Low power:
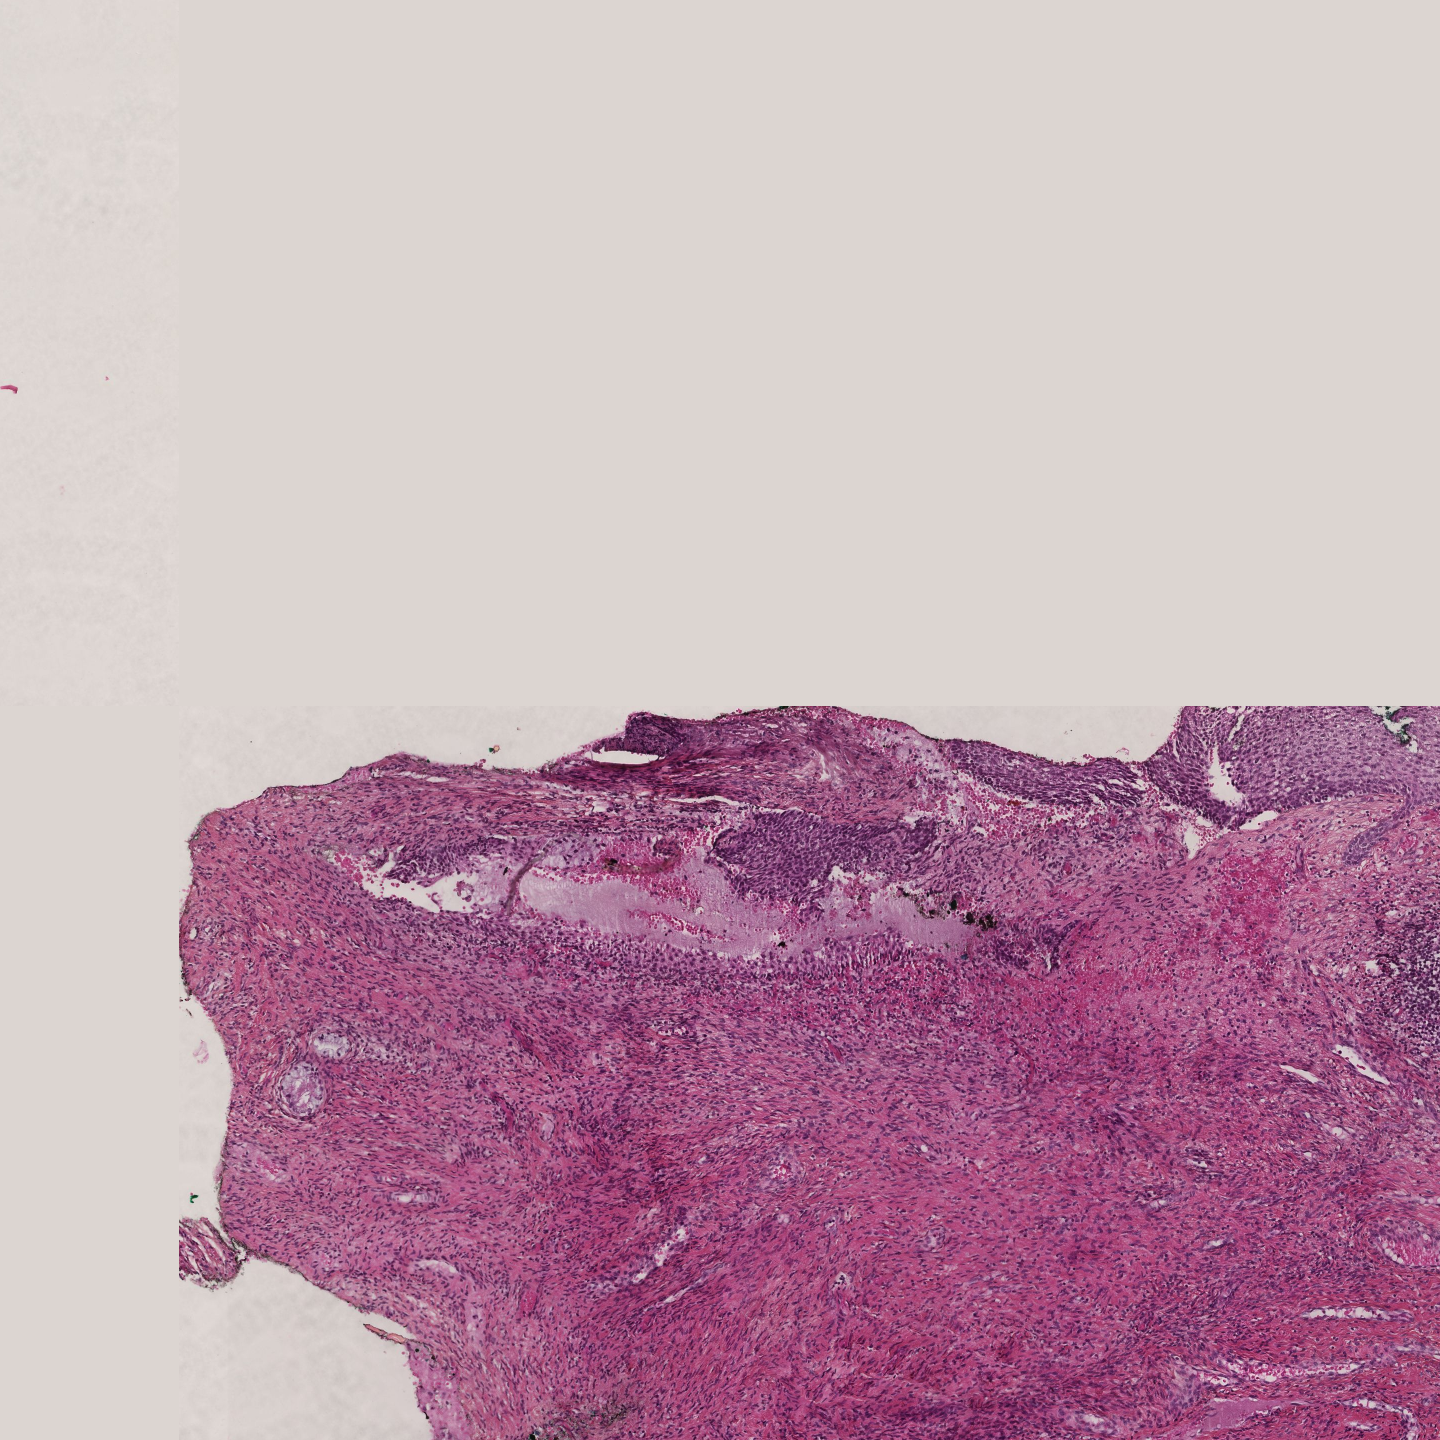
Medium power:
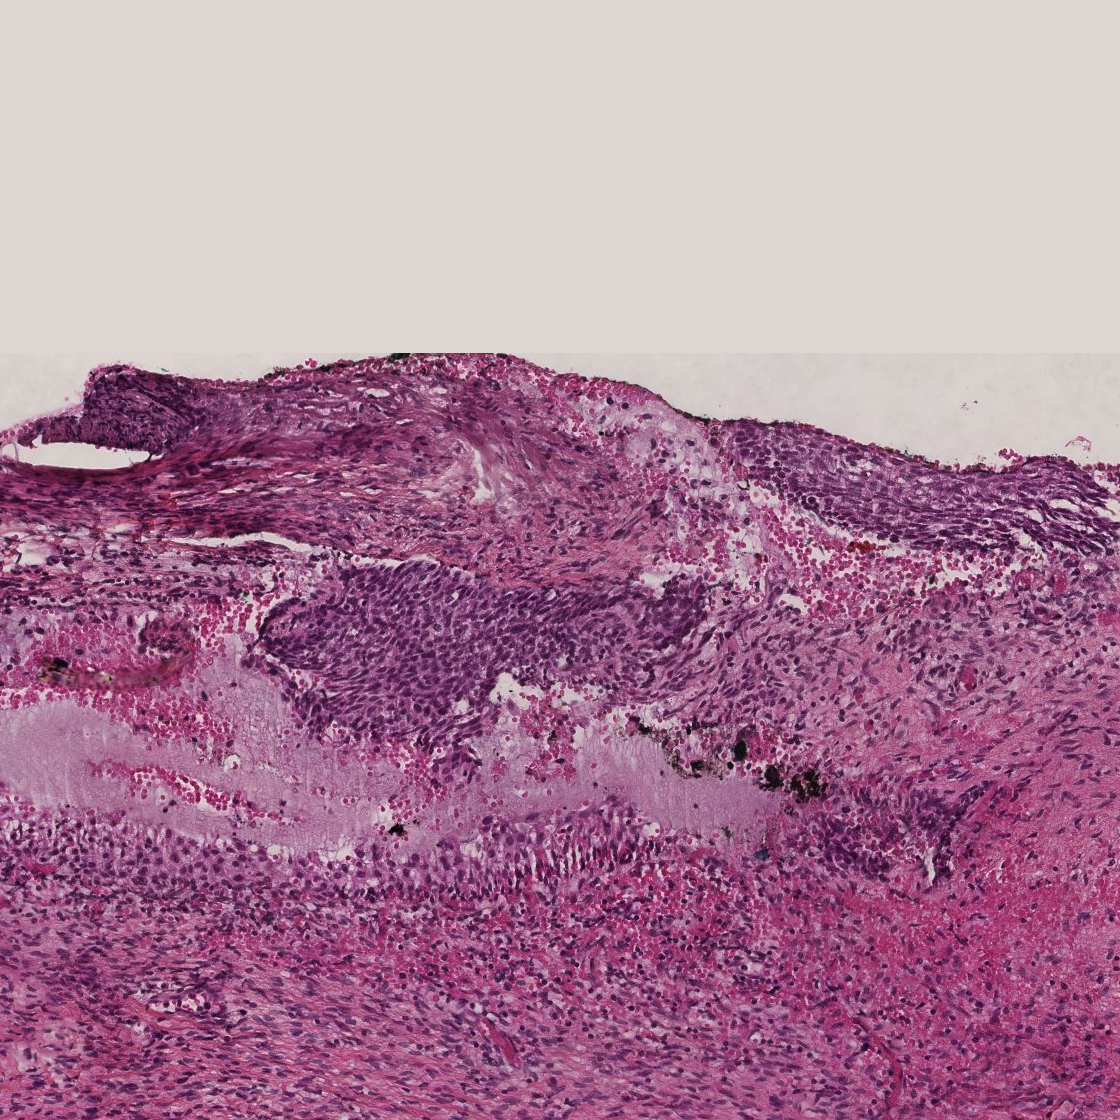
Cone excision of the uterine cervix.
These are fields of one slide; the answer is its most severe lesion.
High-grade squamous intraepithelial lesion.